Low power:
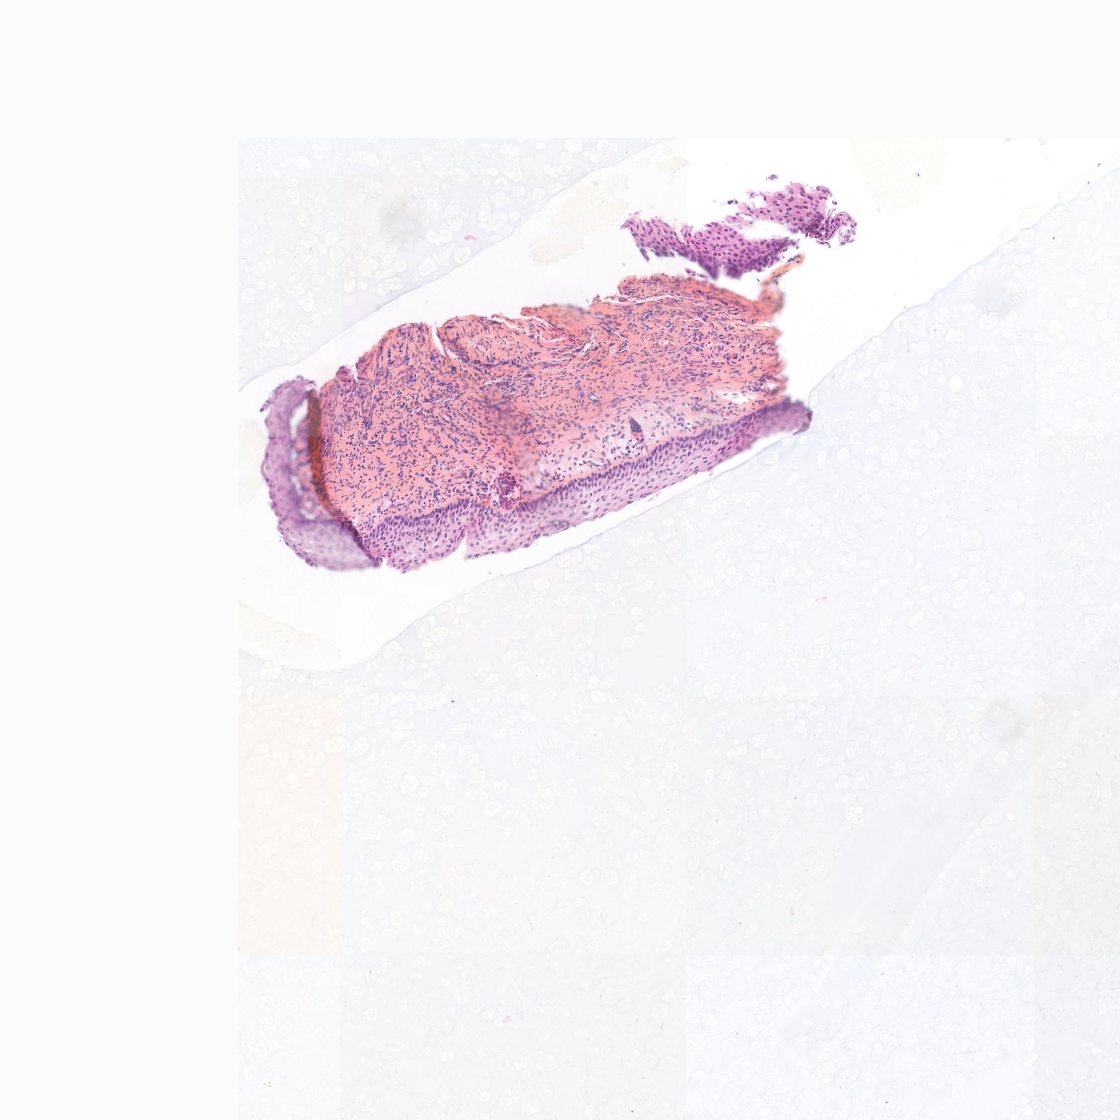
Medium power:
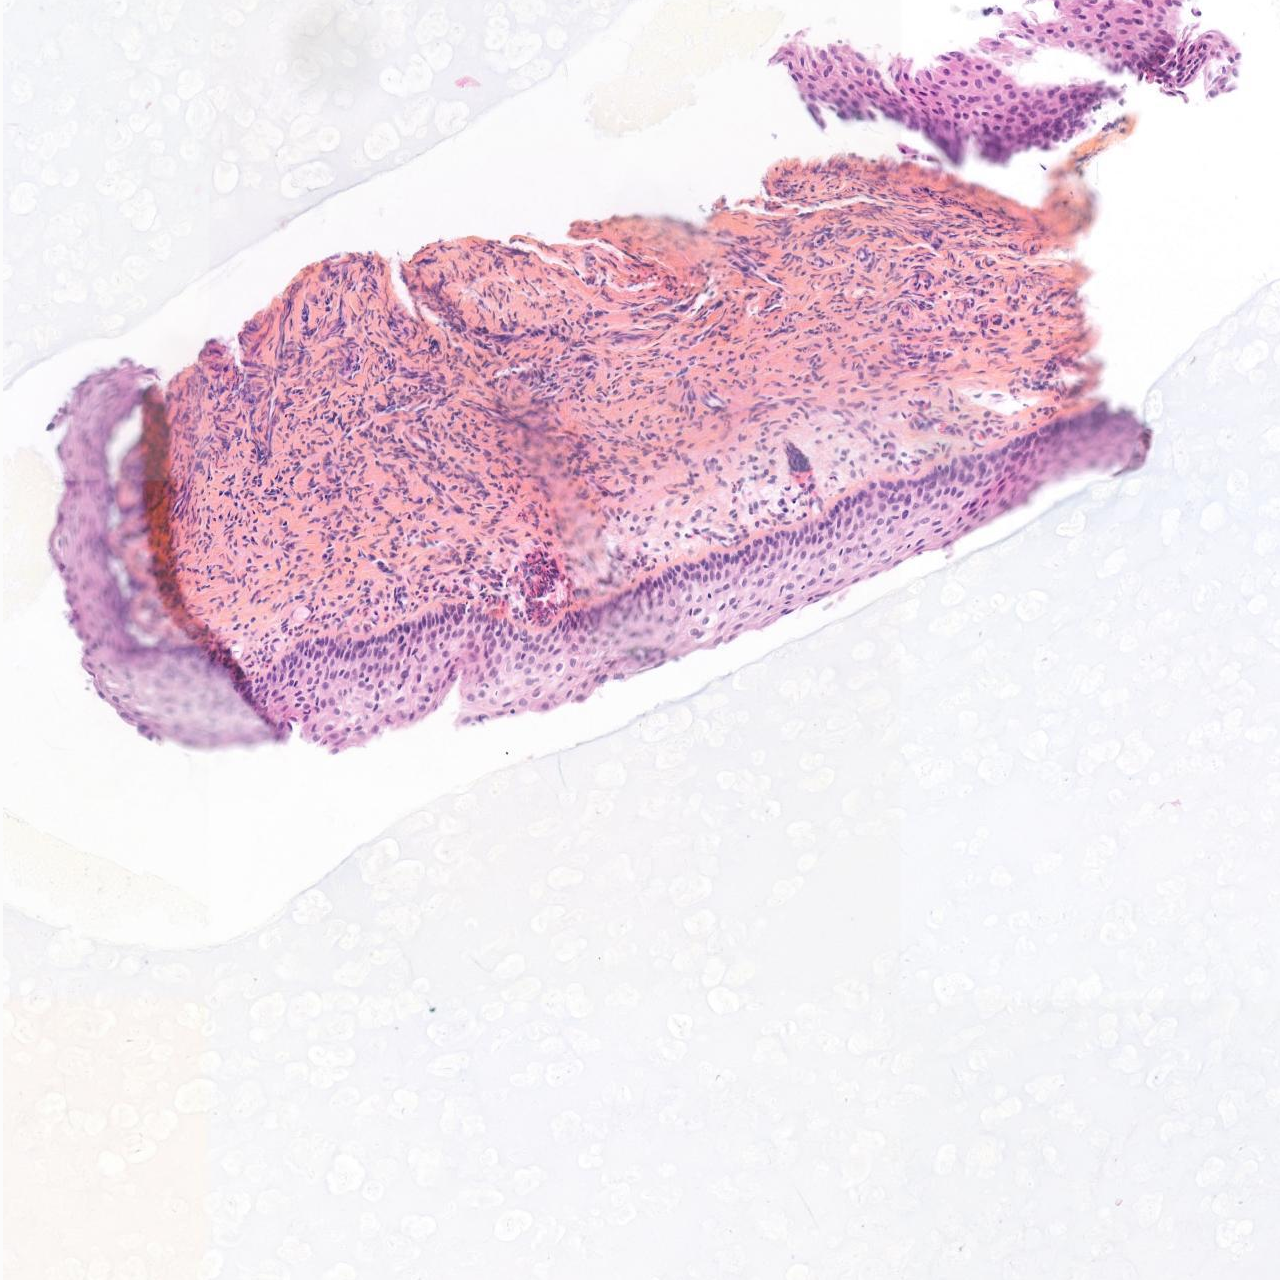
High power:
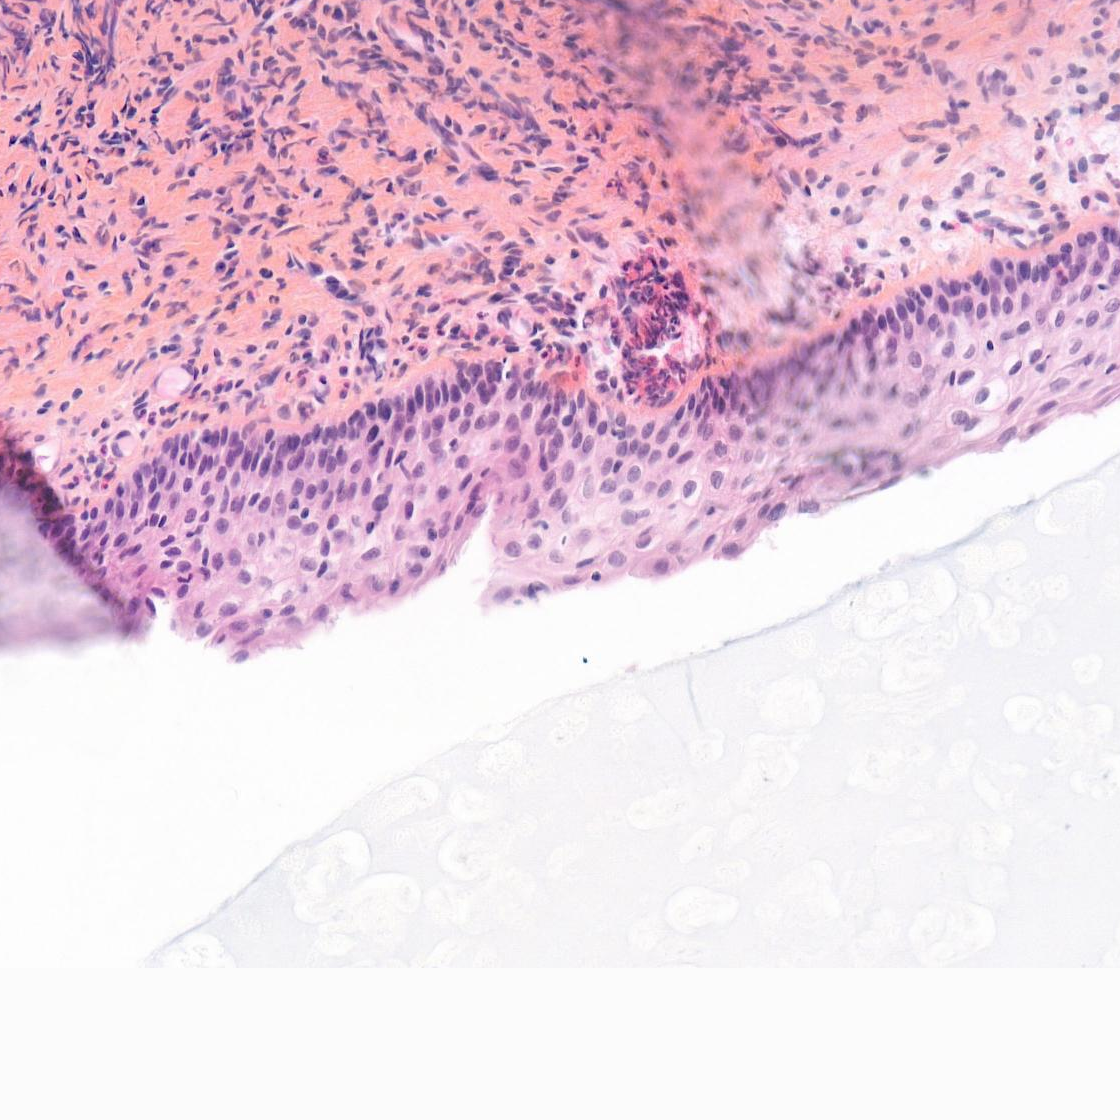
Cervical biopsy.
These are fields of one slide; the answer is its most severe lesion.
Most severe finding on the slide: benign (normal or subnormal).